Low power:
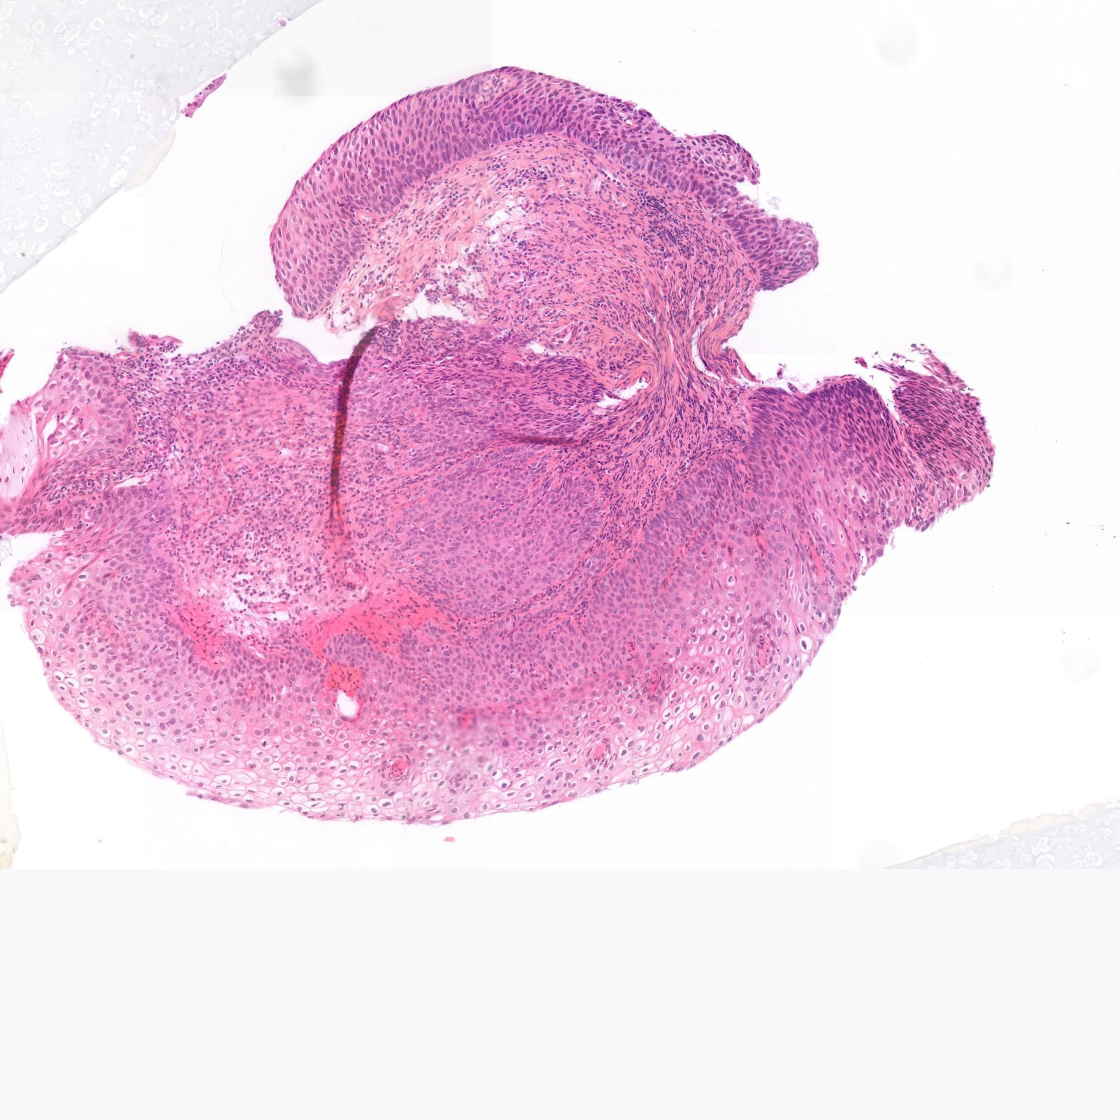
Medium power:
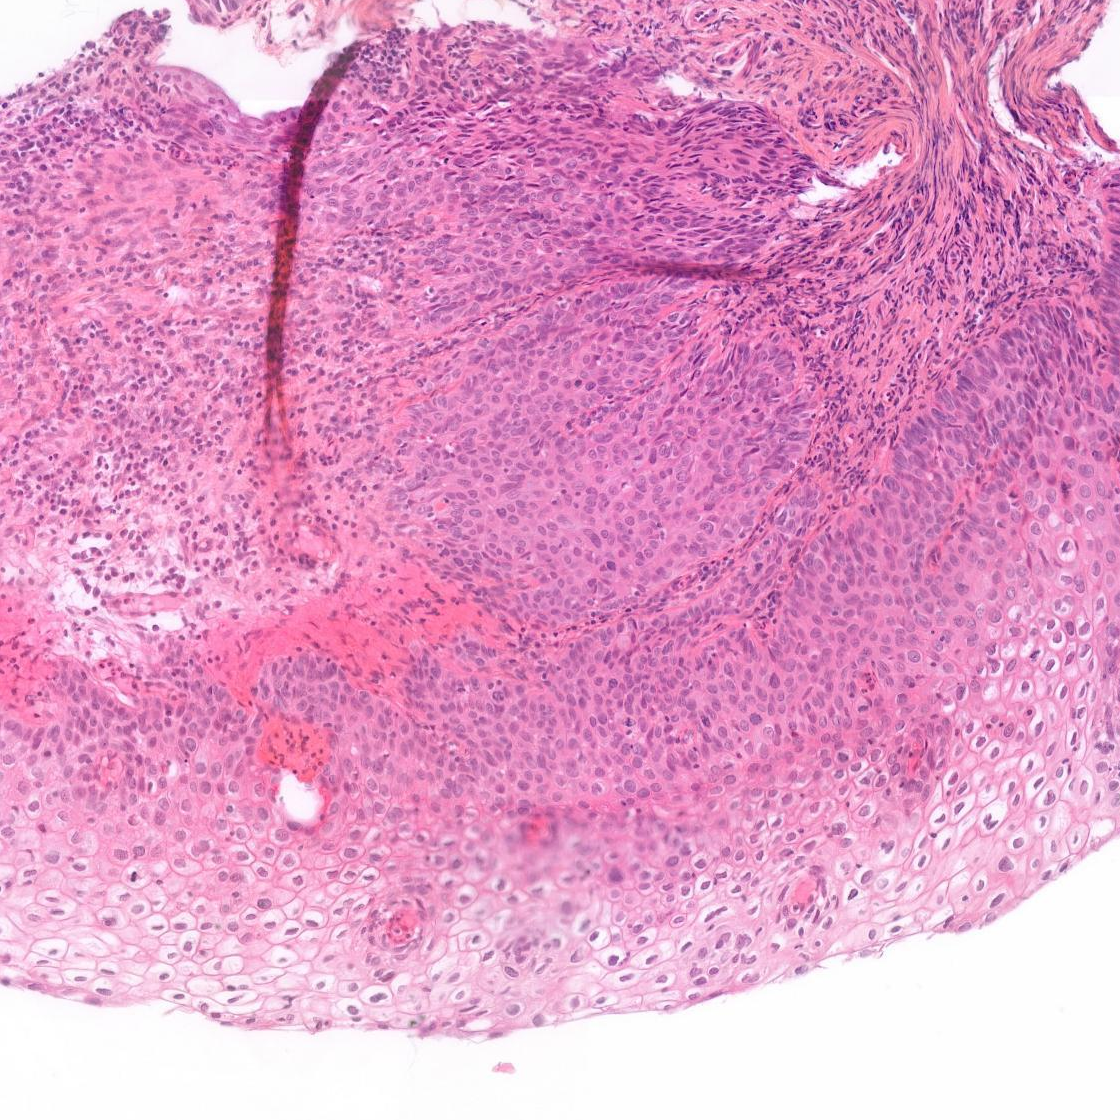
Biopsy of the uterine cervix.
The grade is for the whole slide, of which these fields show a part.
HSIL (high-grade squamous intraepithelial lesion).